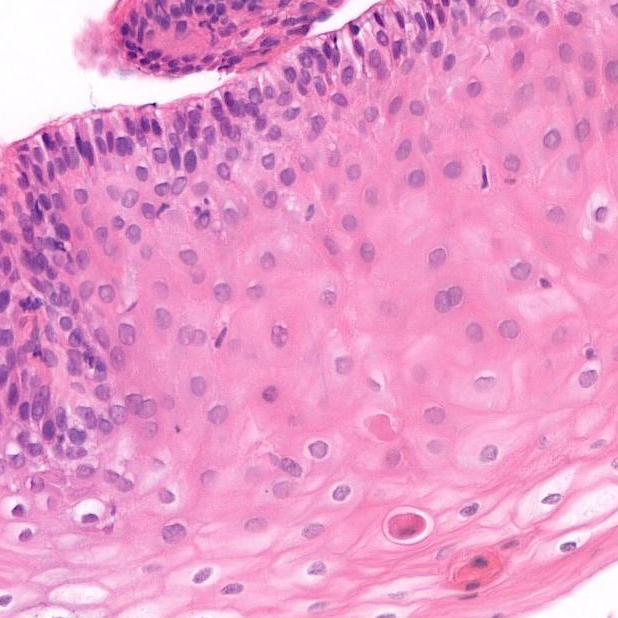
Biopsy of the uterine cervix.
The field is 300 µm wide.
Benign.